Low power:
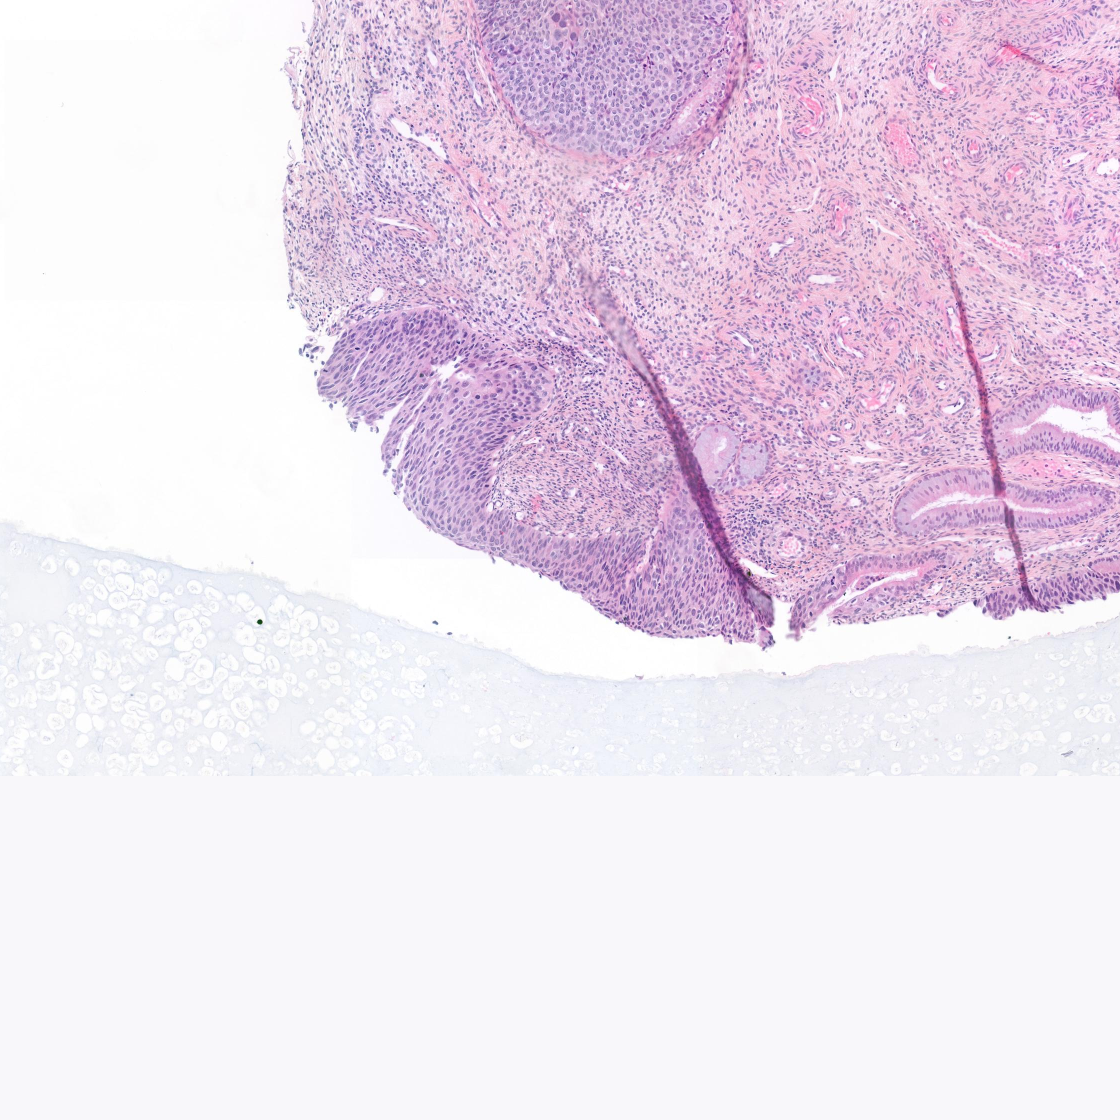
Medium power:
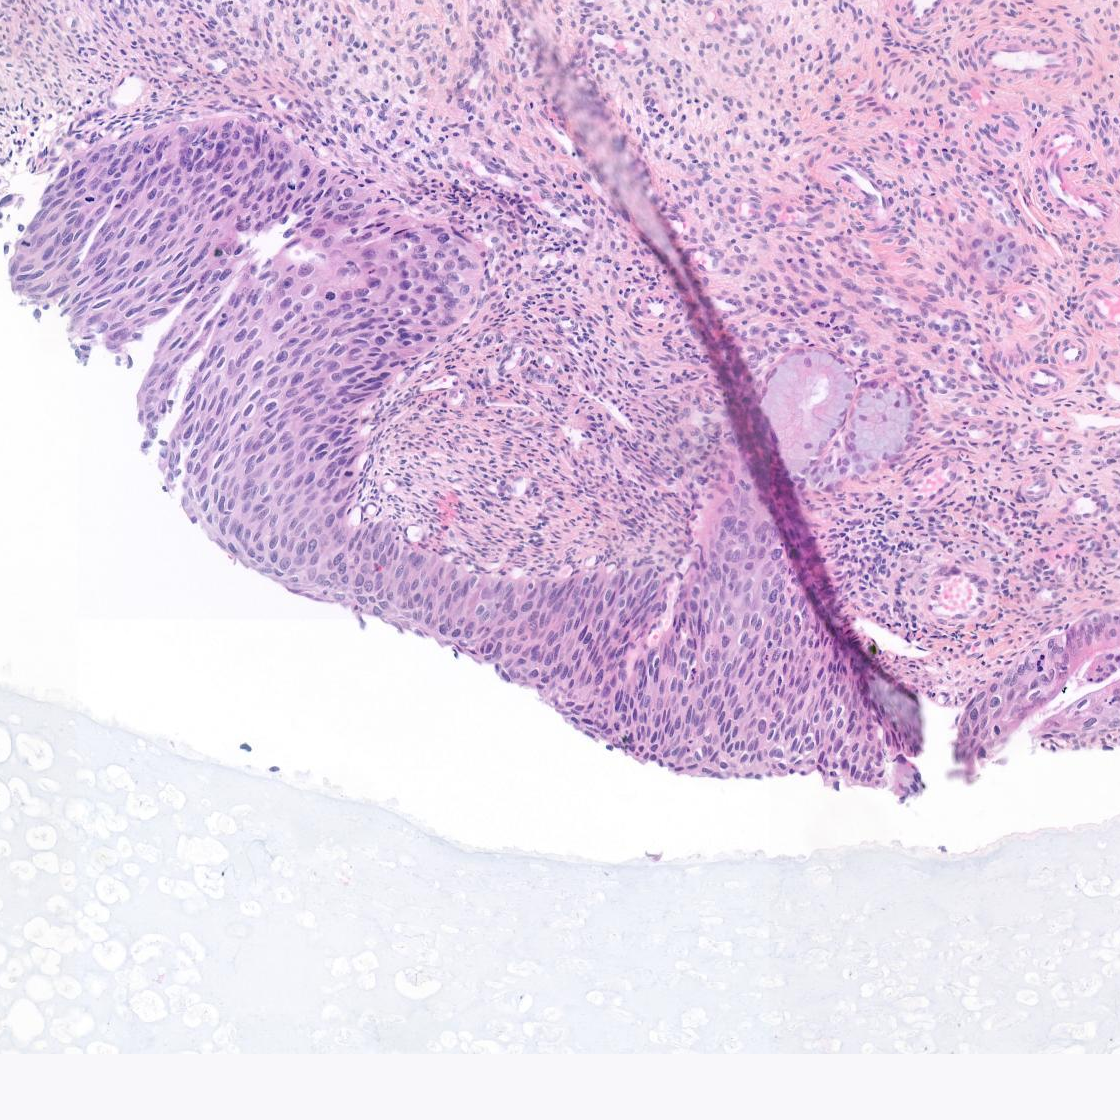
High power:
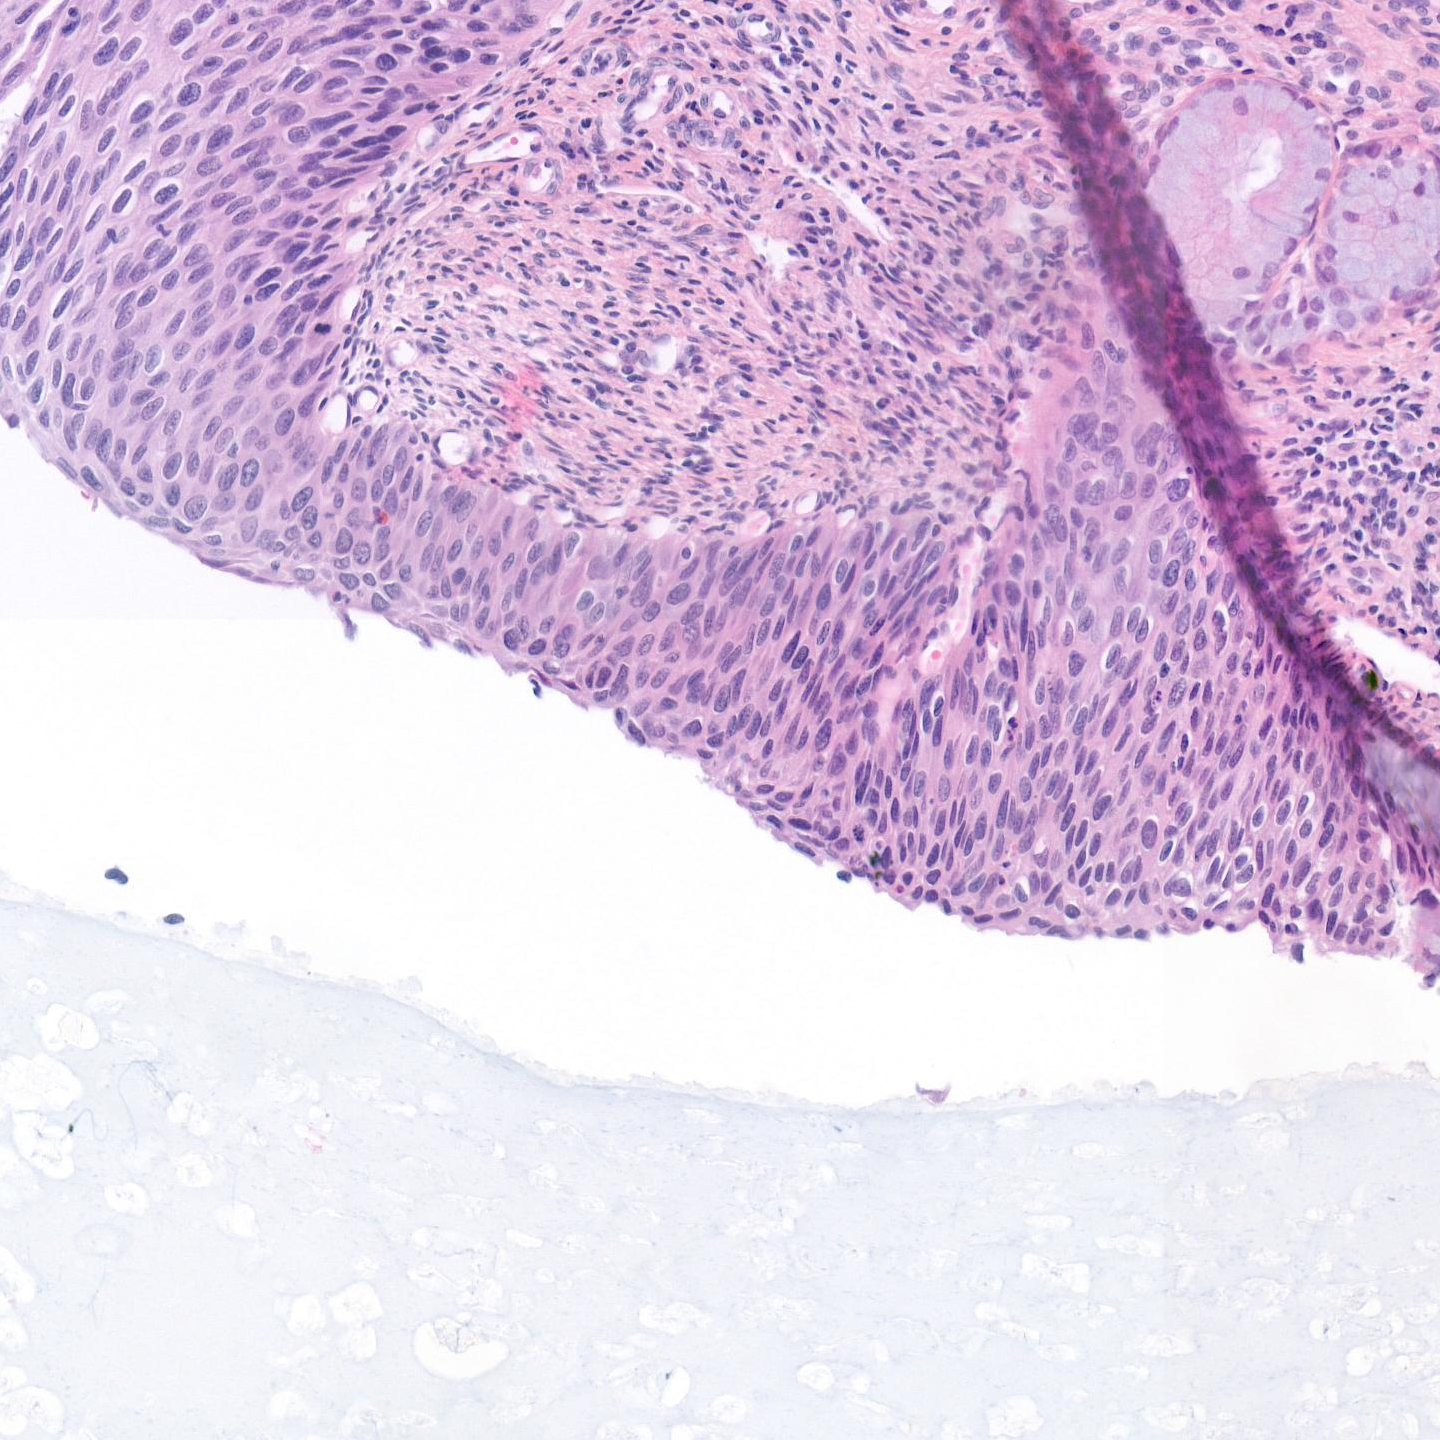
Cervical biopsy.
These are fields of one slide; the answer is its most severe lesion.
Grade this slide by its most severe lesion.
Most severe finding on the slide: HSIL (high-grade squamous intraepithelial lesion).